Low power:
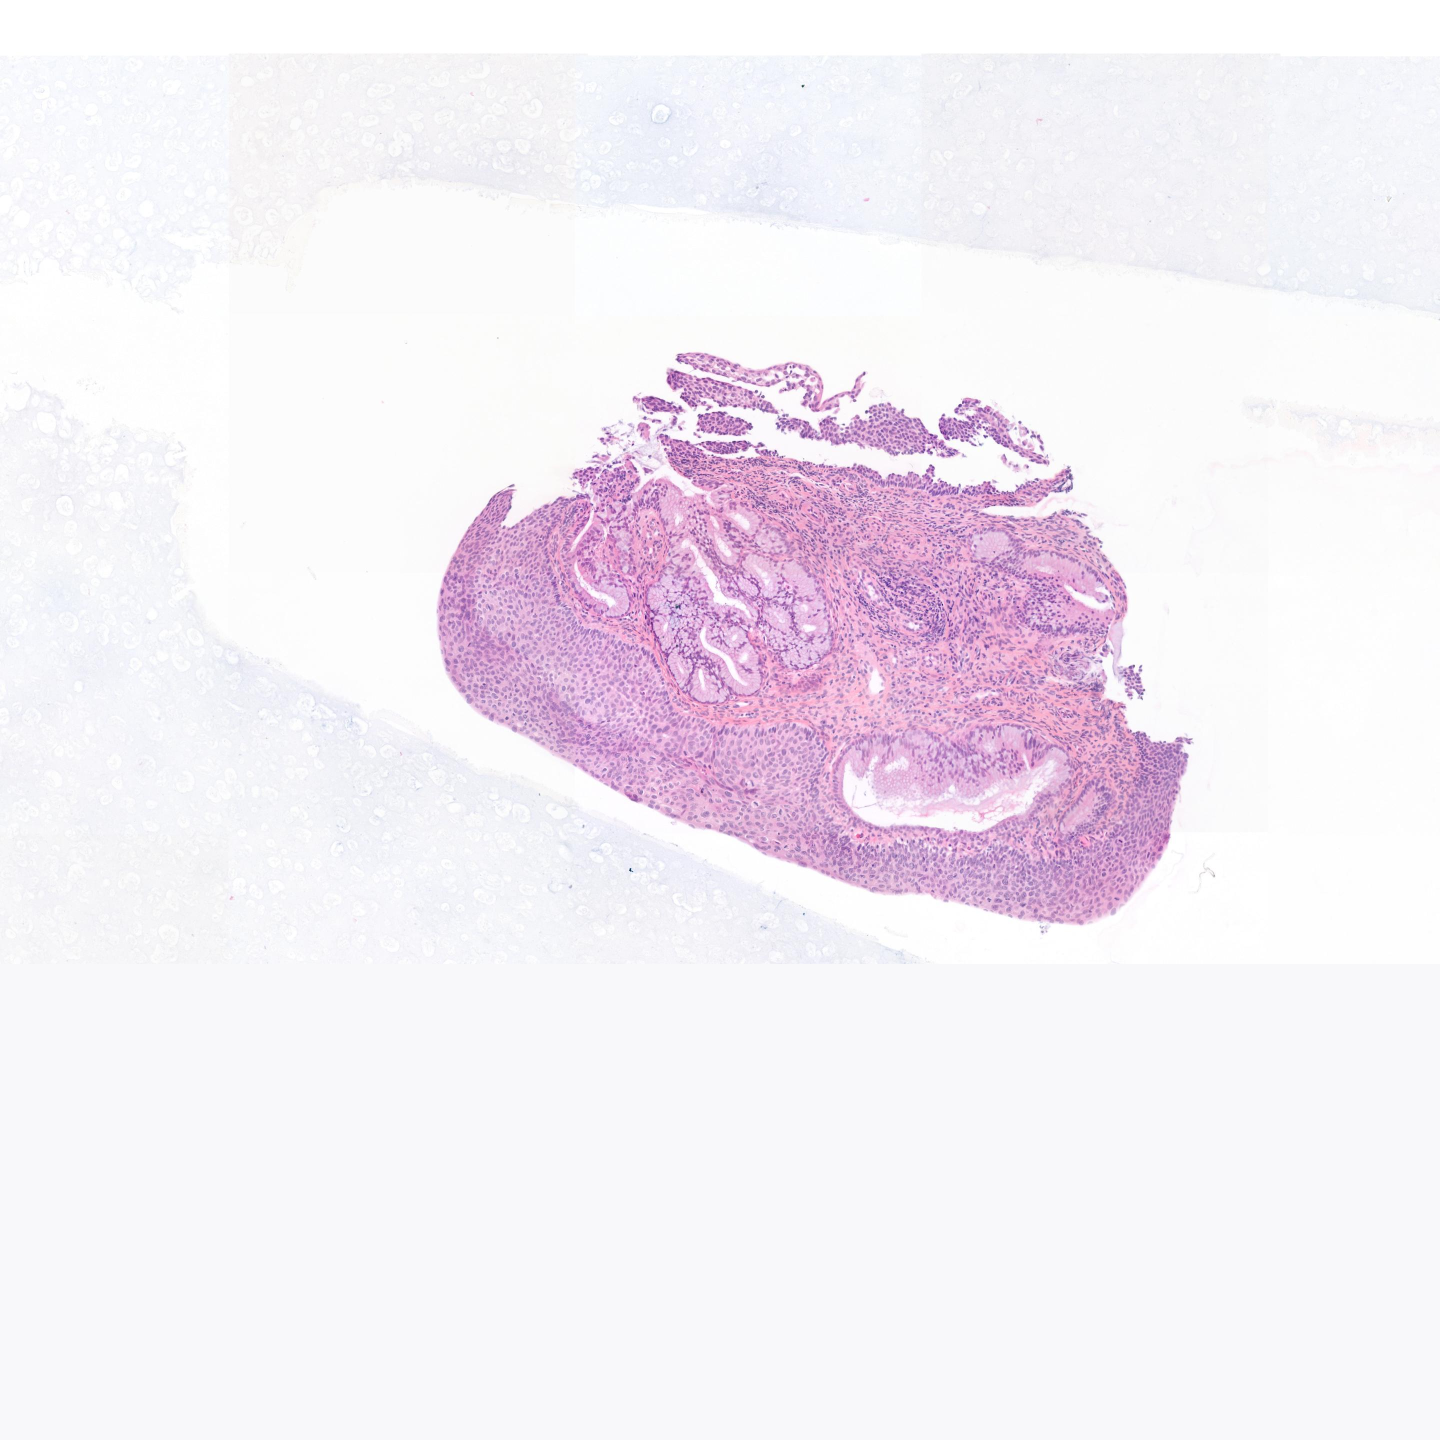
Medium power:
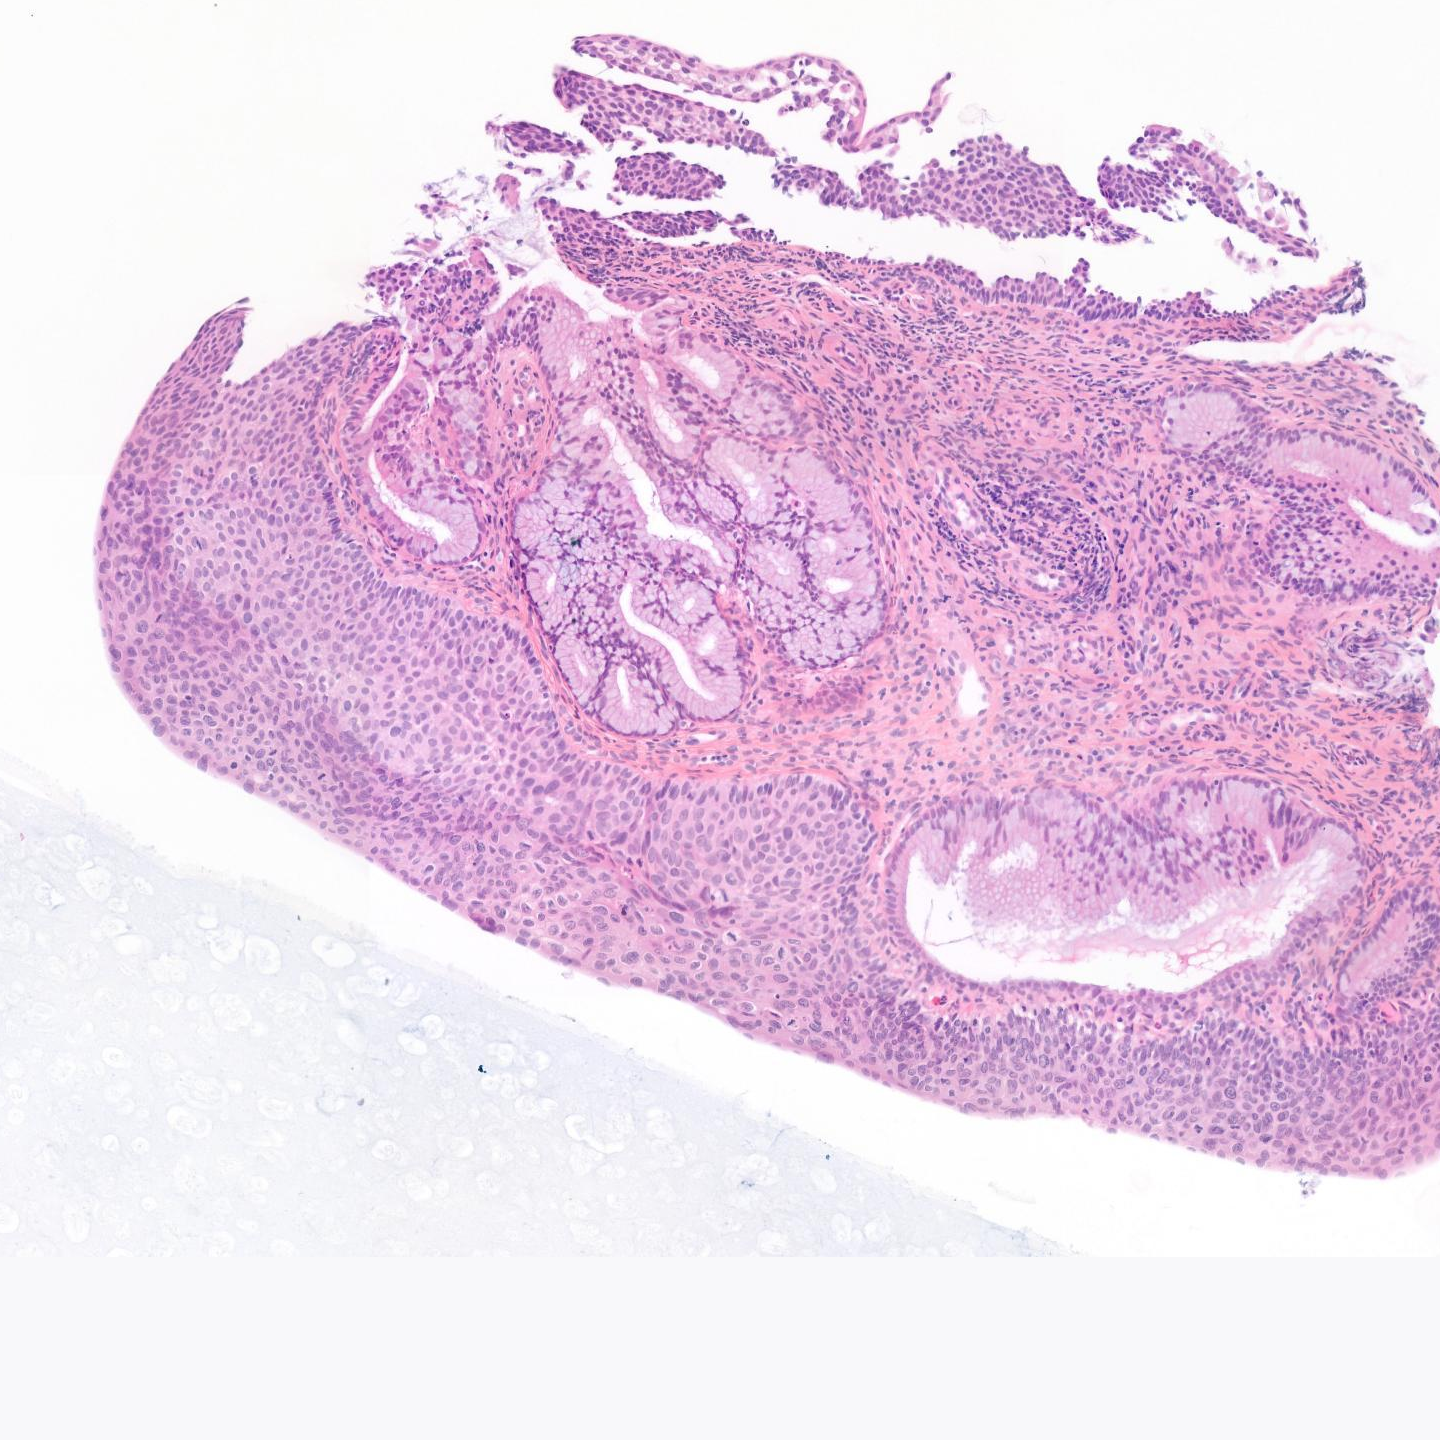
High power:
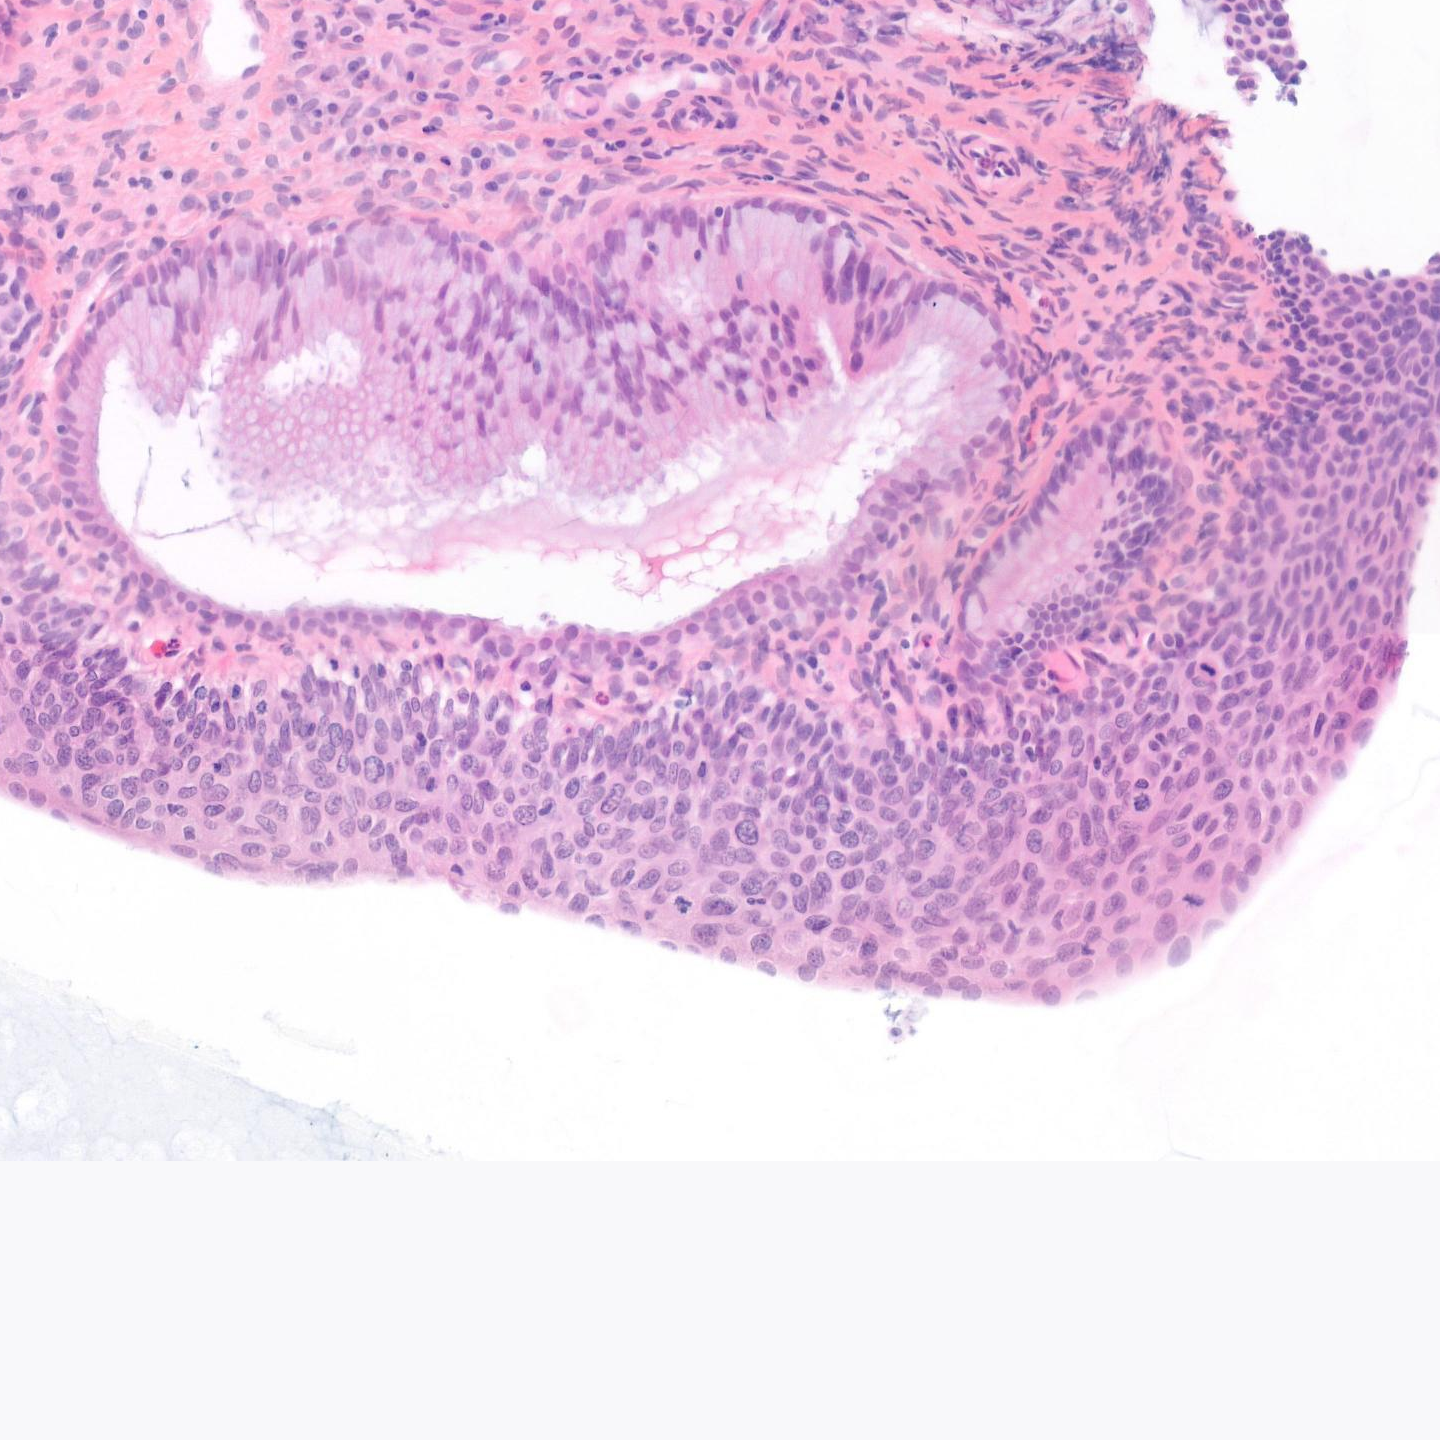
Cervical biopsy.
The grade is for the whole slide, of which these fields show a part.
Slide grade: HSIL (high-grade squamous intraepithelial lesion).